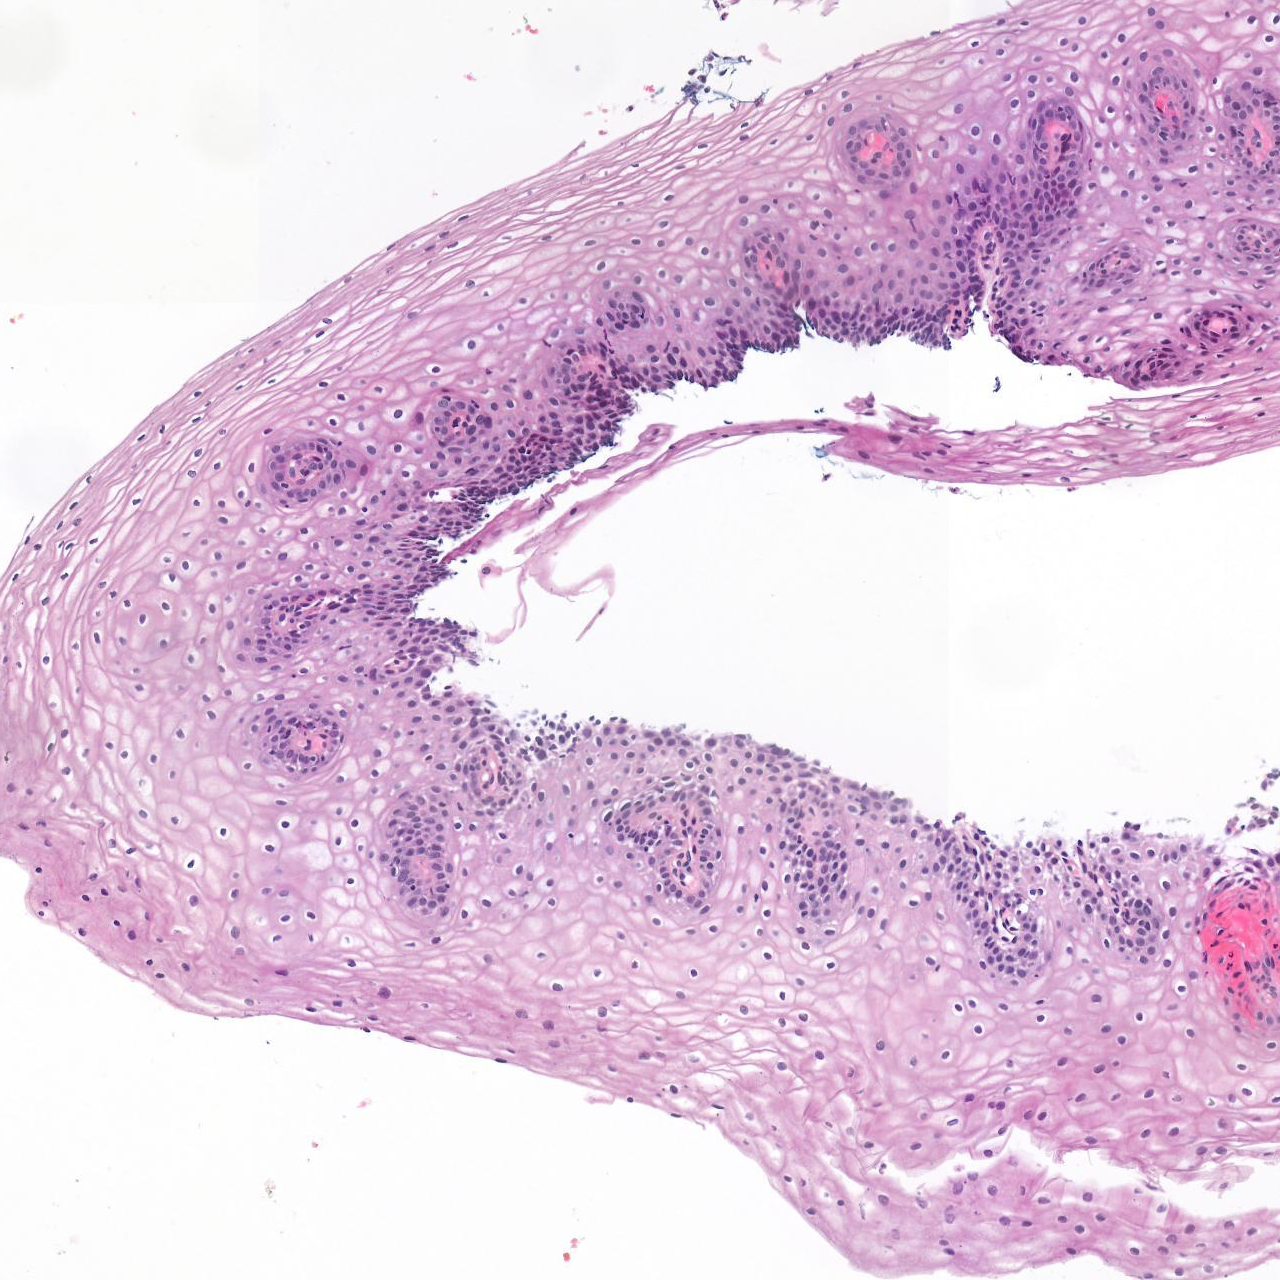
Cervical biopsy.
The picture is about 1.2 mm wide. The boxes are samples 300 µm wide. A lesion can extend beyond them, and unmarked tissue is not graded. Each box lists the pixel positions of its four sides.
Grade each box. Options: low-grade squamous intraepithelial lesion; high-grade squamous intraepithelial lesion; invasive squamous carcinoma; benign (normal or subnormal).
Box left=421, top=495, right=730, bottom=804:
Benign (normal or subnormal).
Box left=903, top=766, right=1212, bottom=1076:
Benign (normal or subnormal).